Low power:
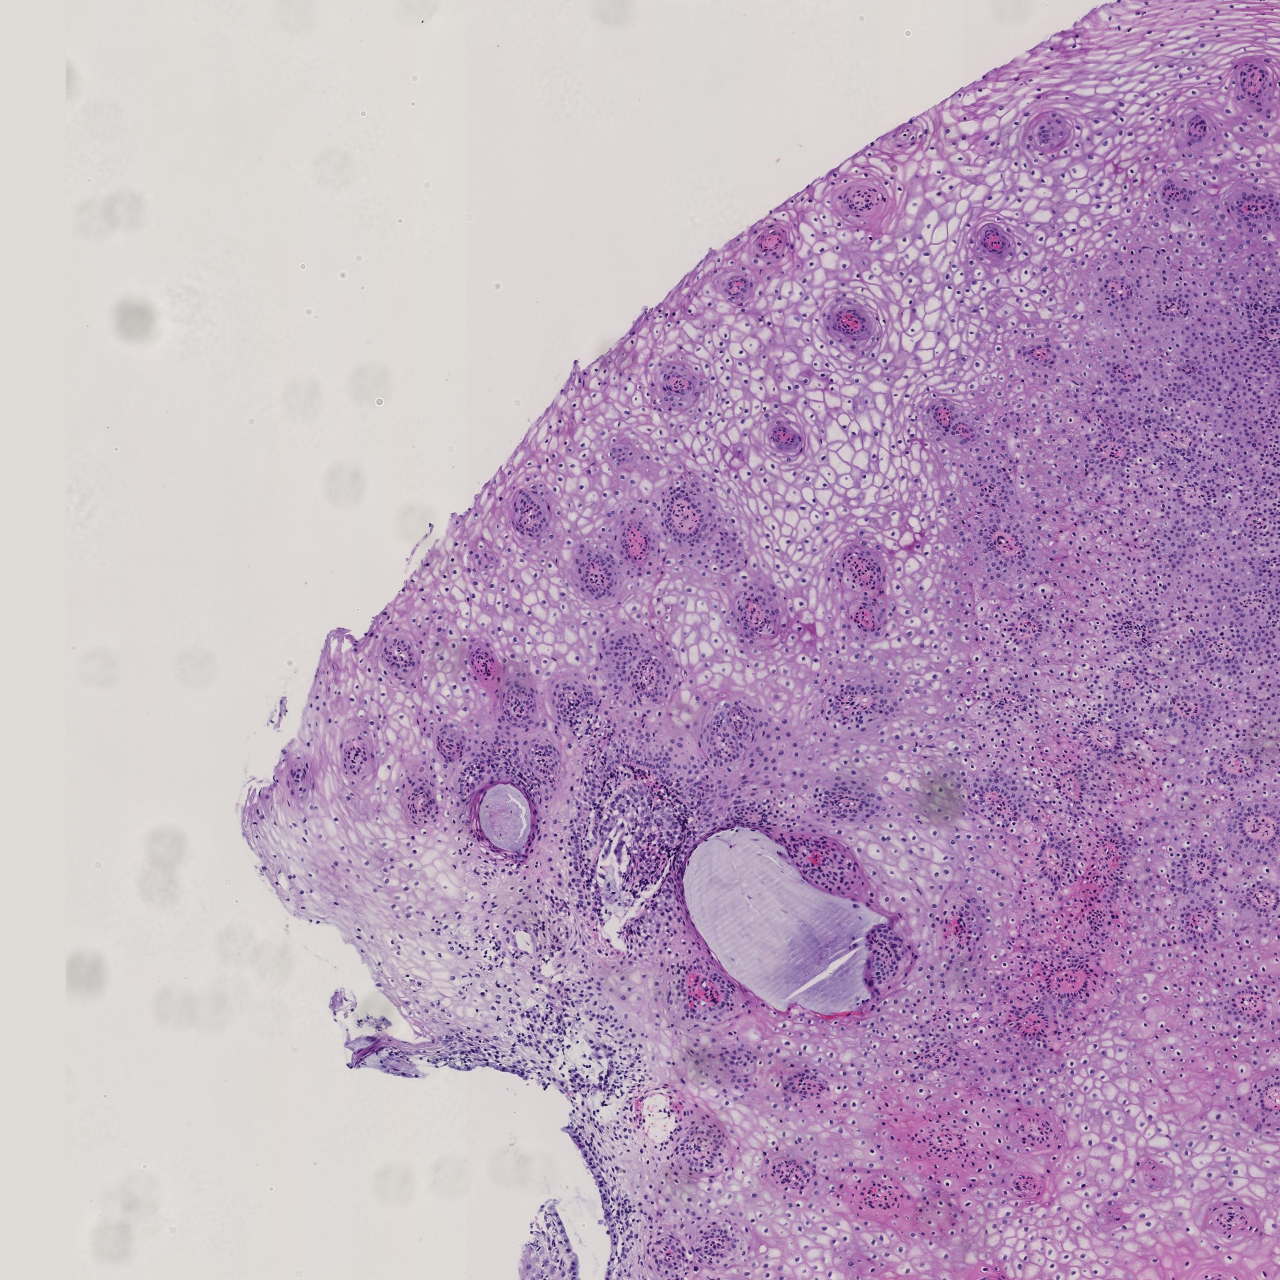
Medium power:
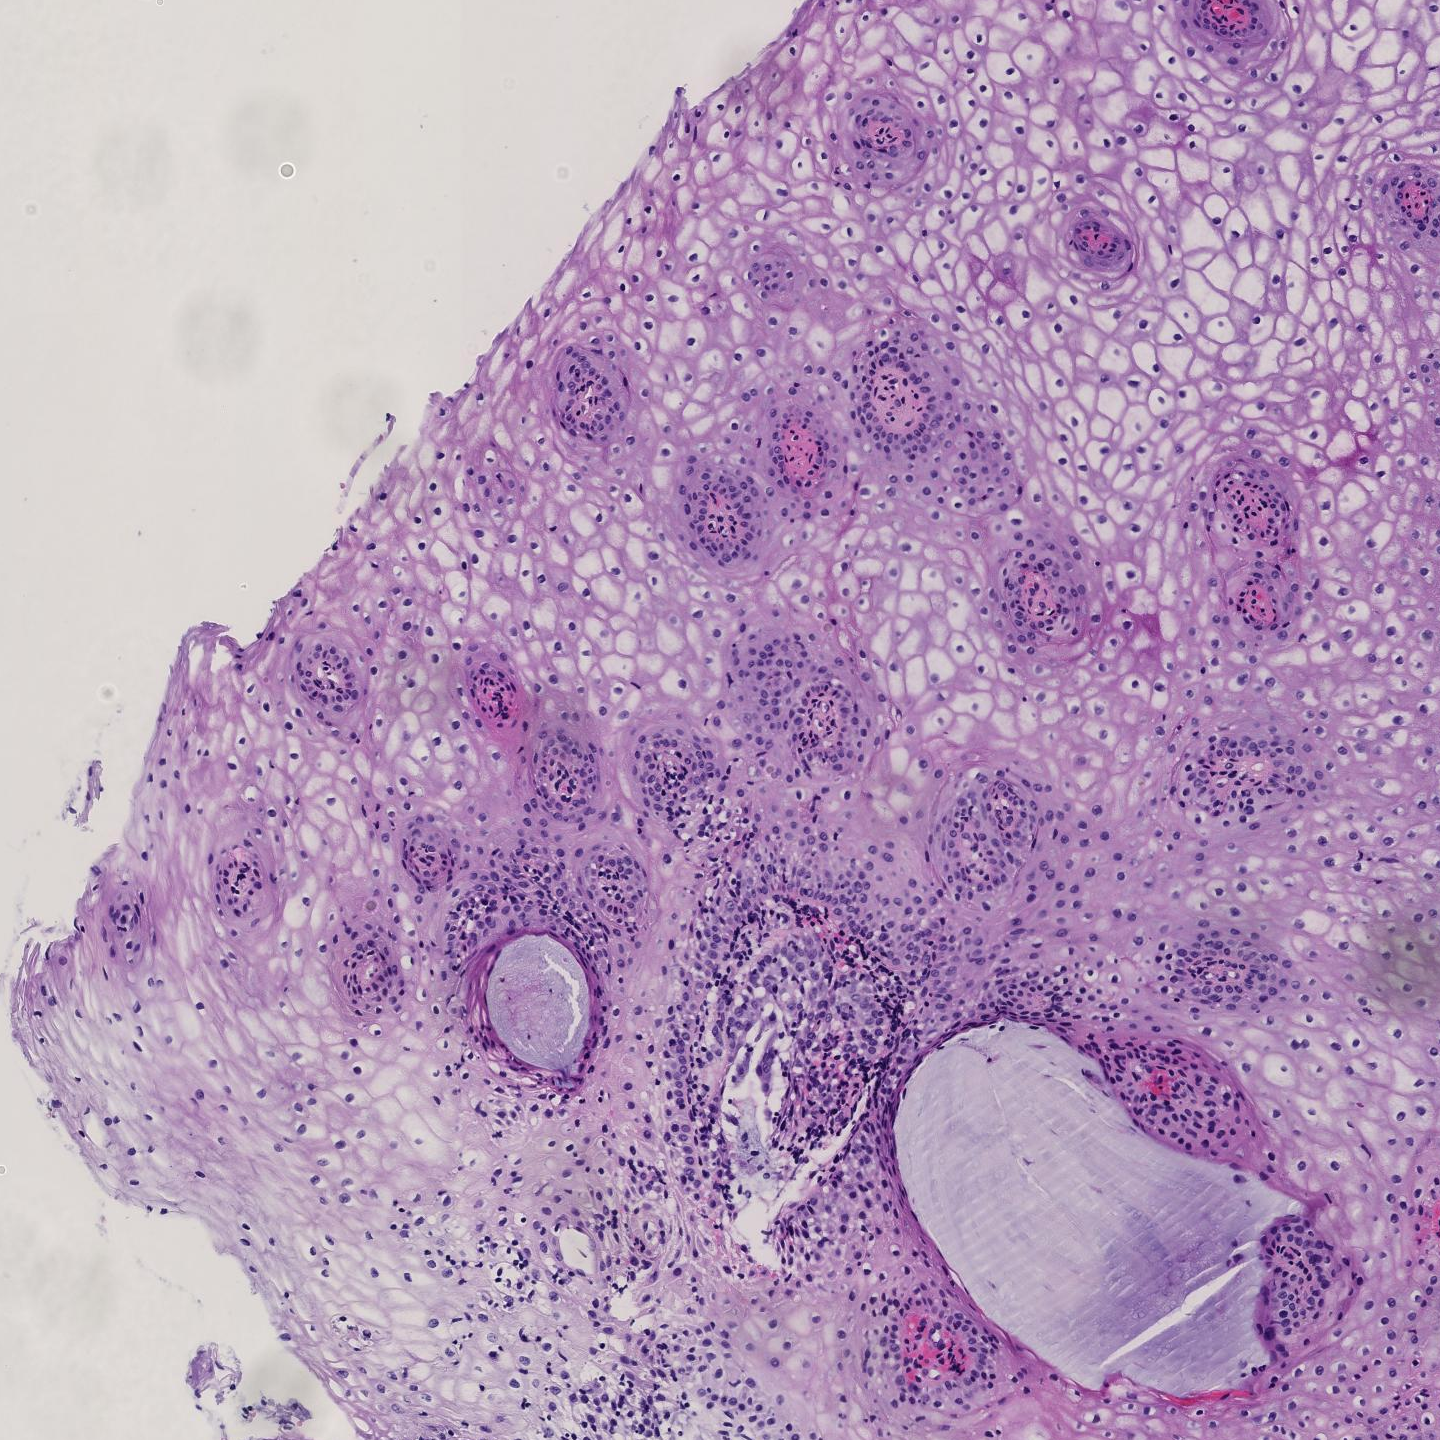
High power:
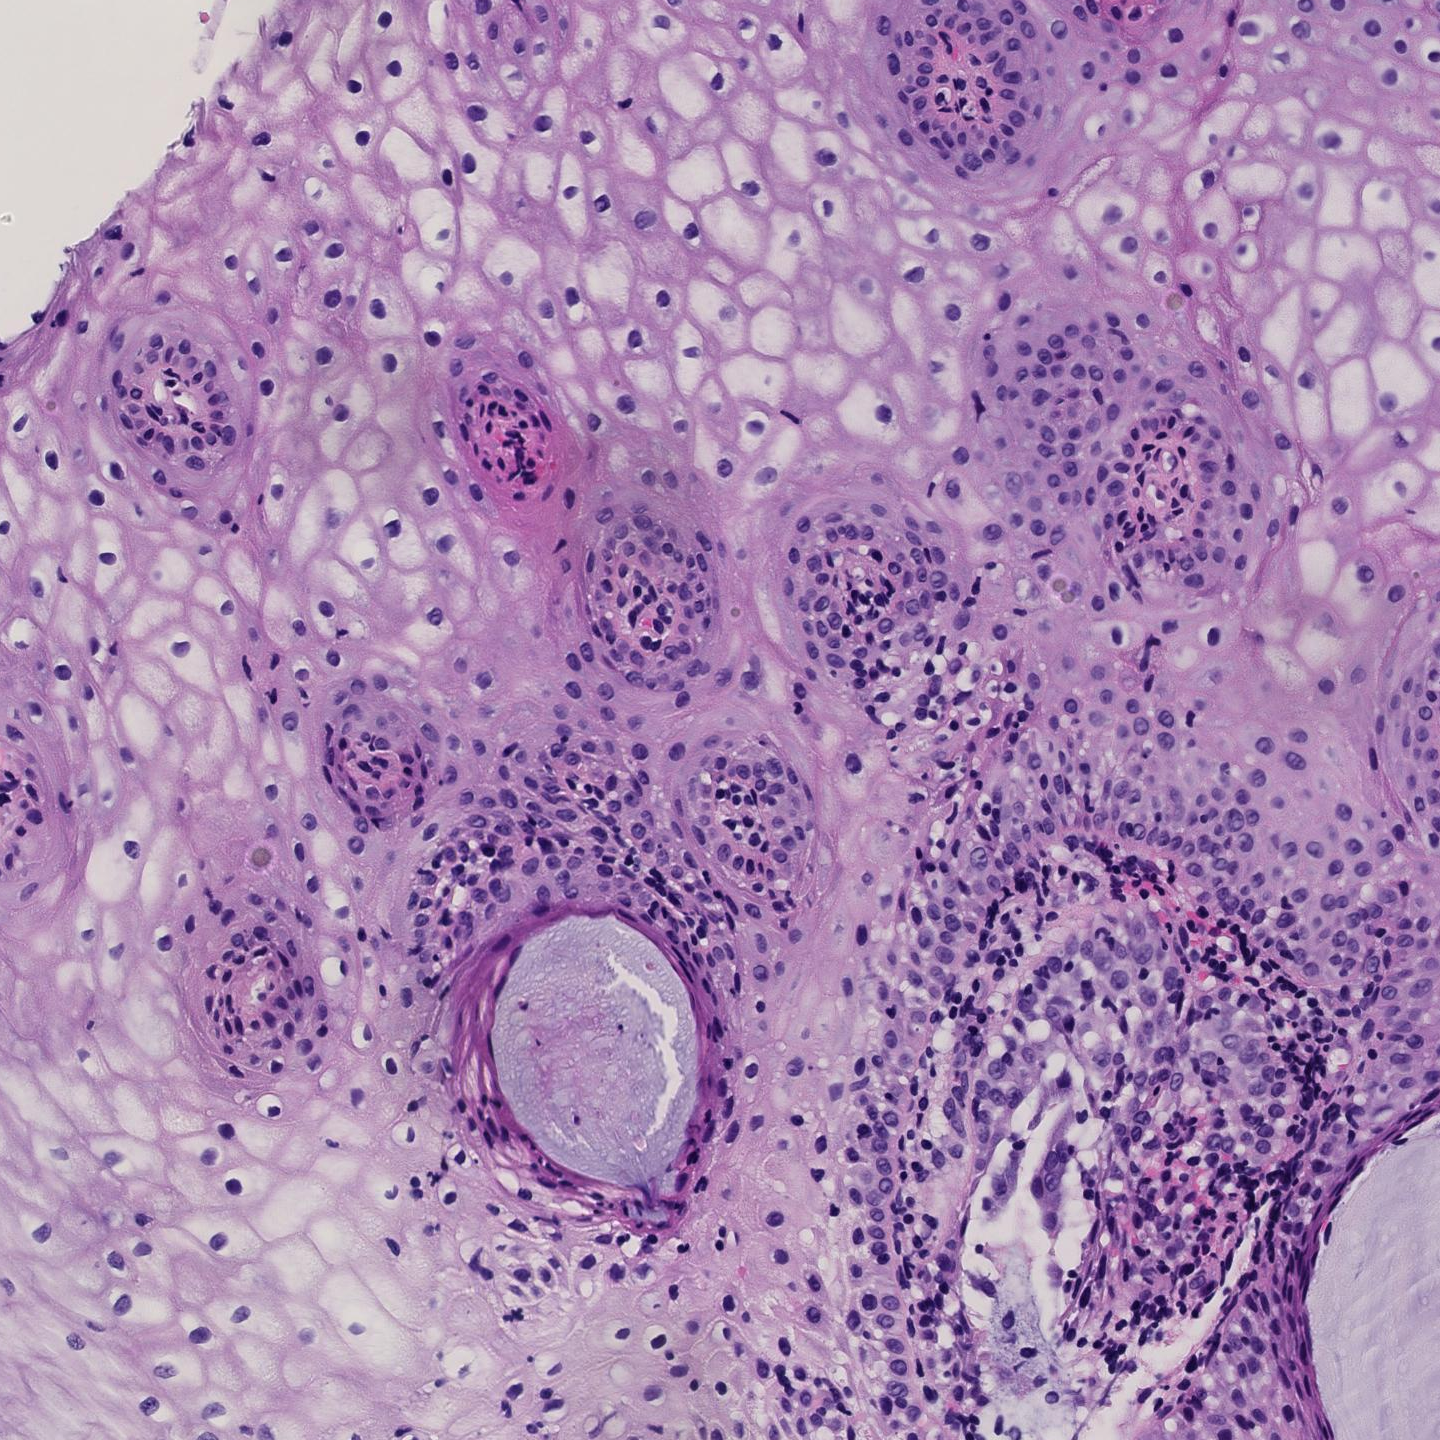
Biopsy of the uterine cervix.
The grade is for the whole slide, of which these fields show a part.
Slide grade: benign (normal or subnormal).